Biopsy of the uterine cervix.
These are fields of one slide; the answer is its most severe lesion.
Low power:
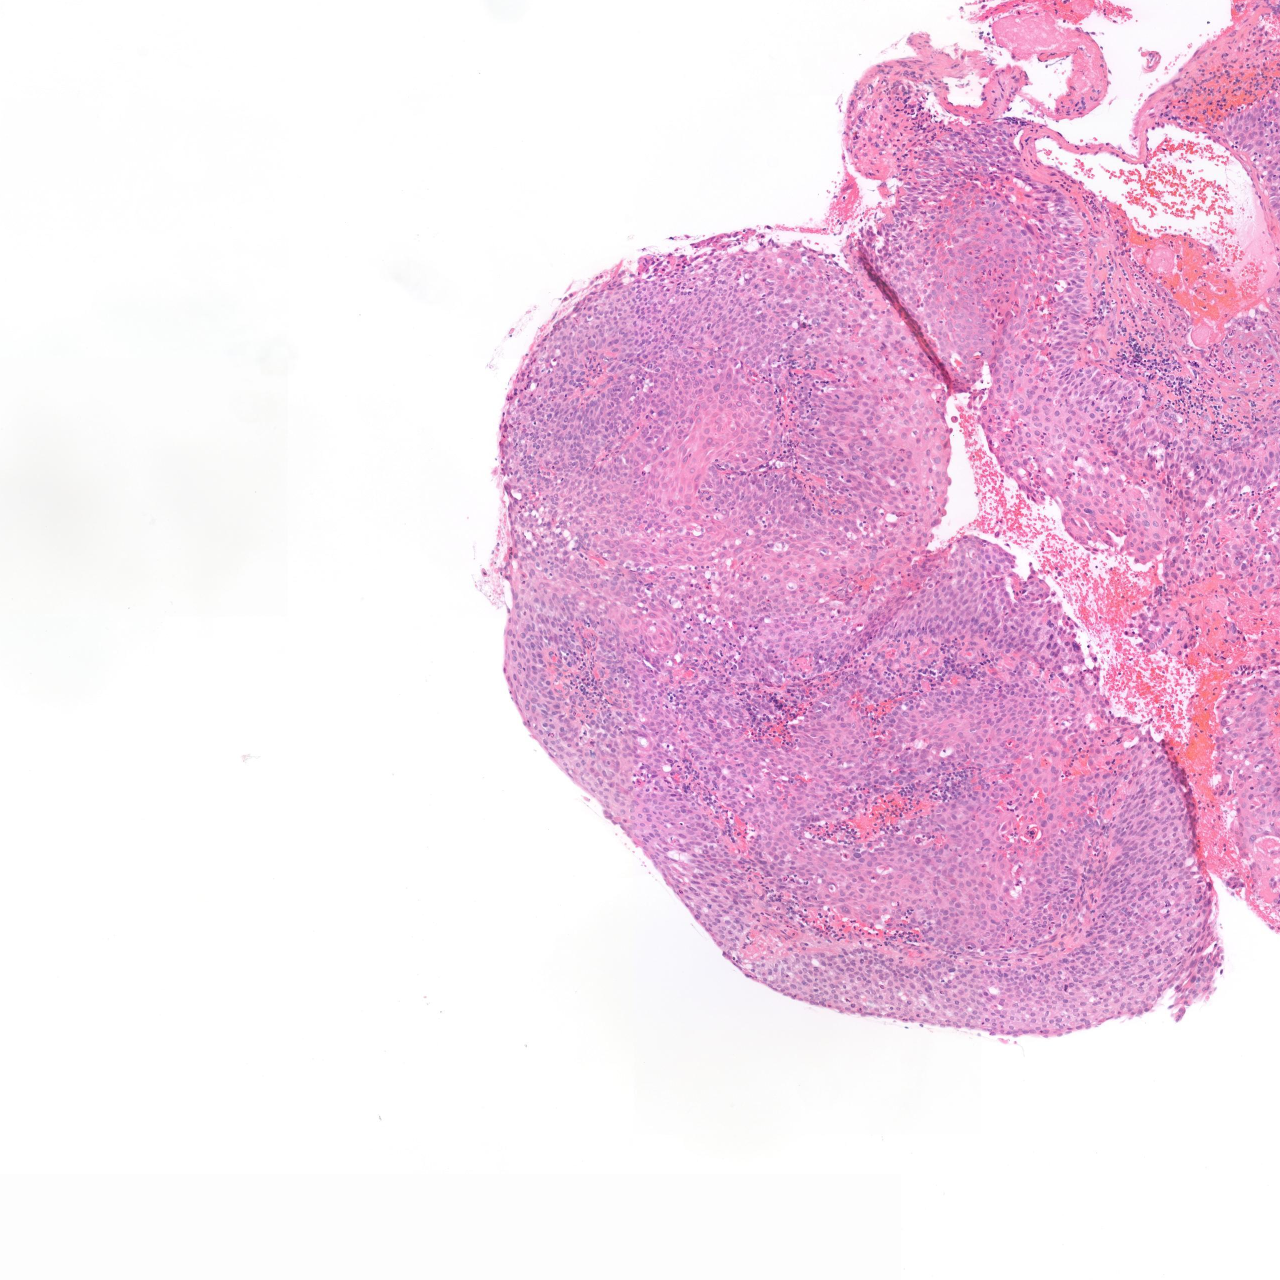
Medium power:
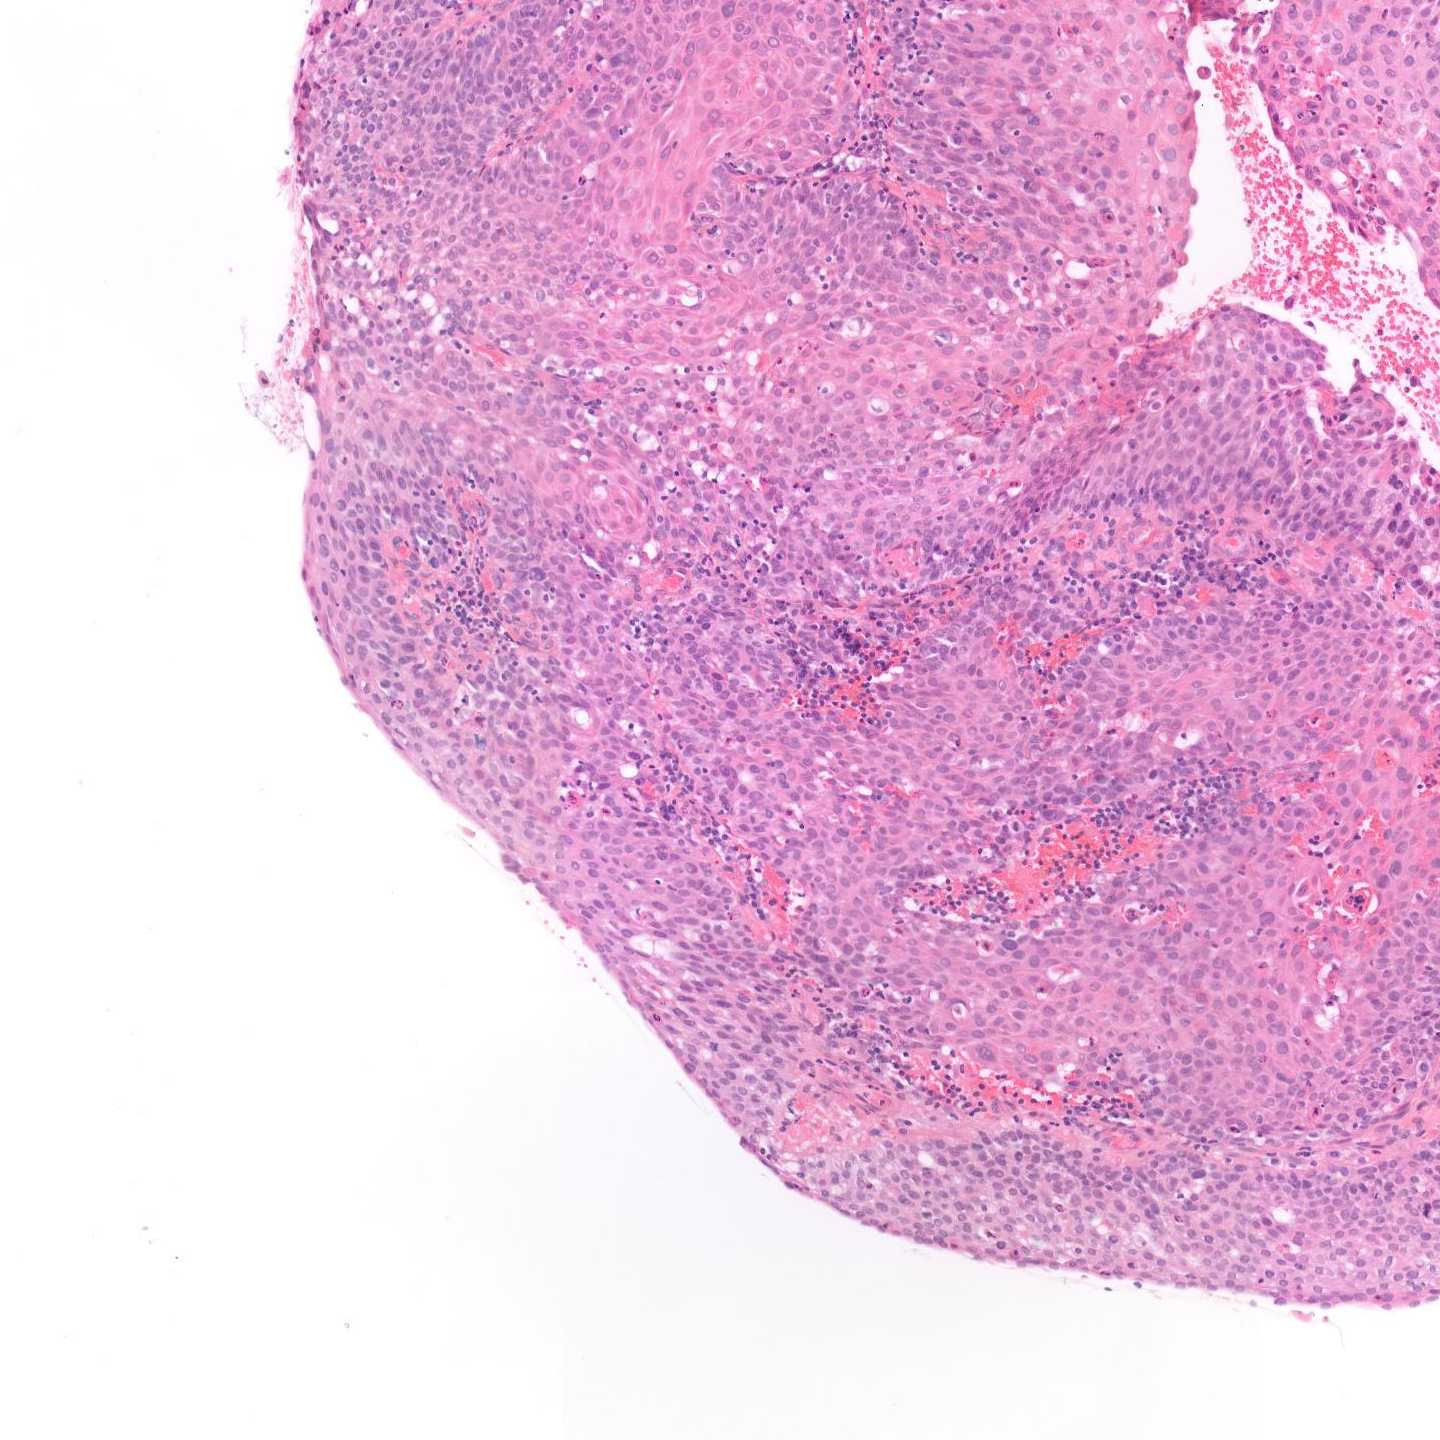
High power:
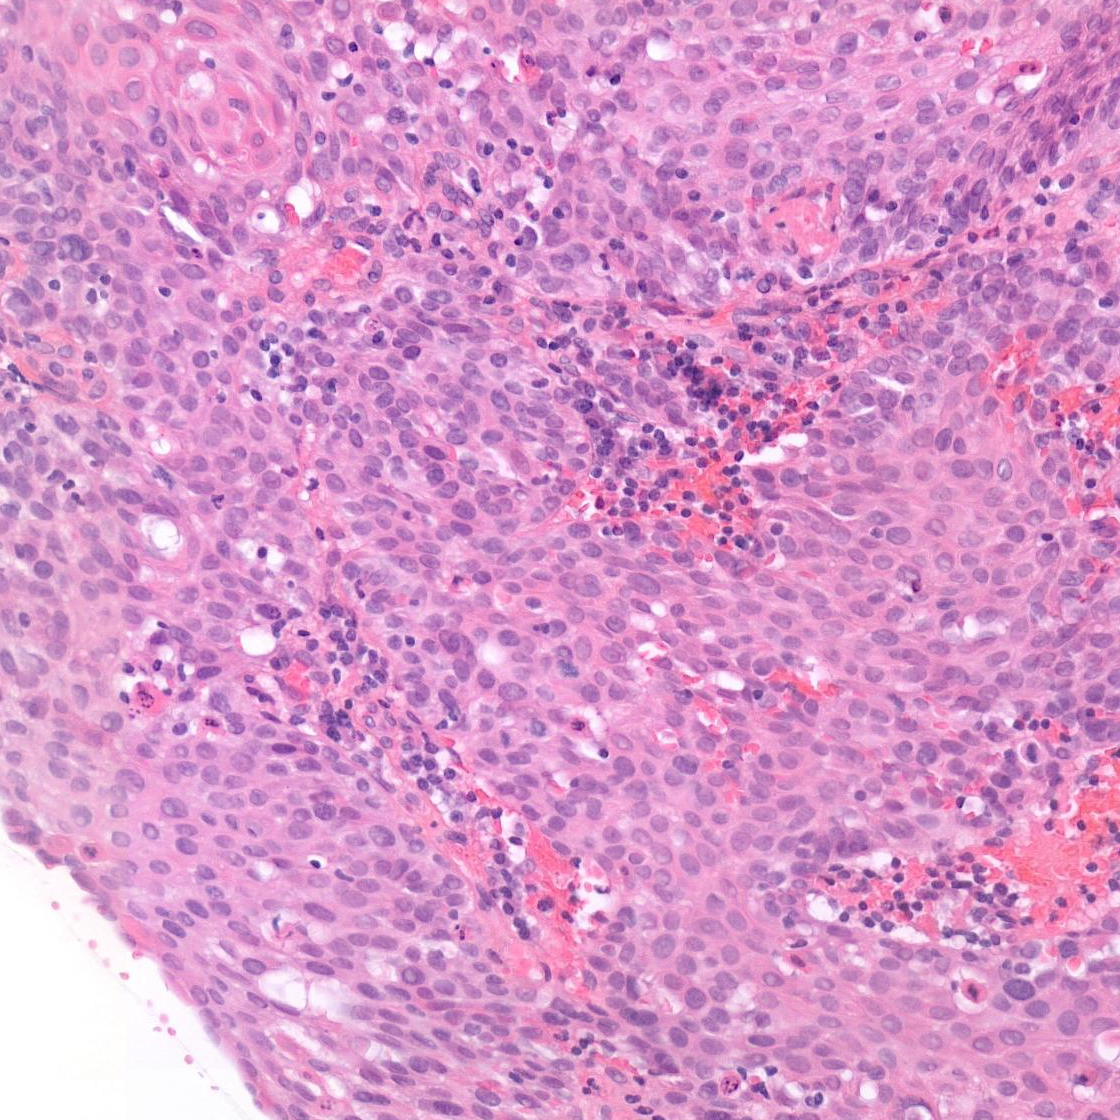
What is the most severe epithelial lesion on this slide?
Most severe finding on the slide: invasive squamous carcinoma.